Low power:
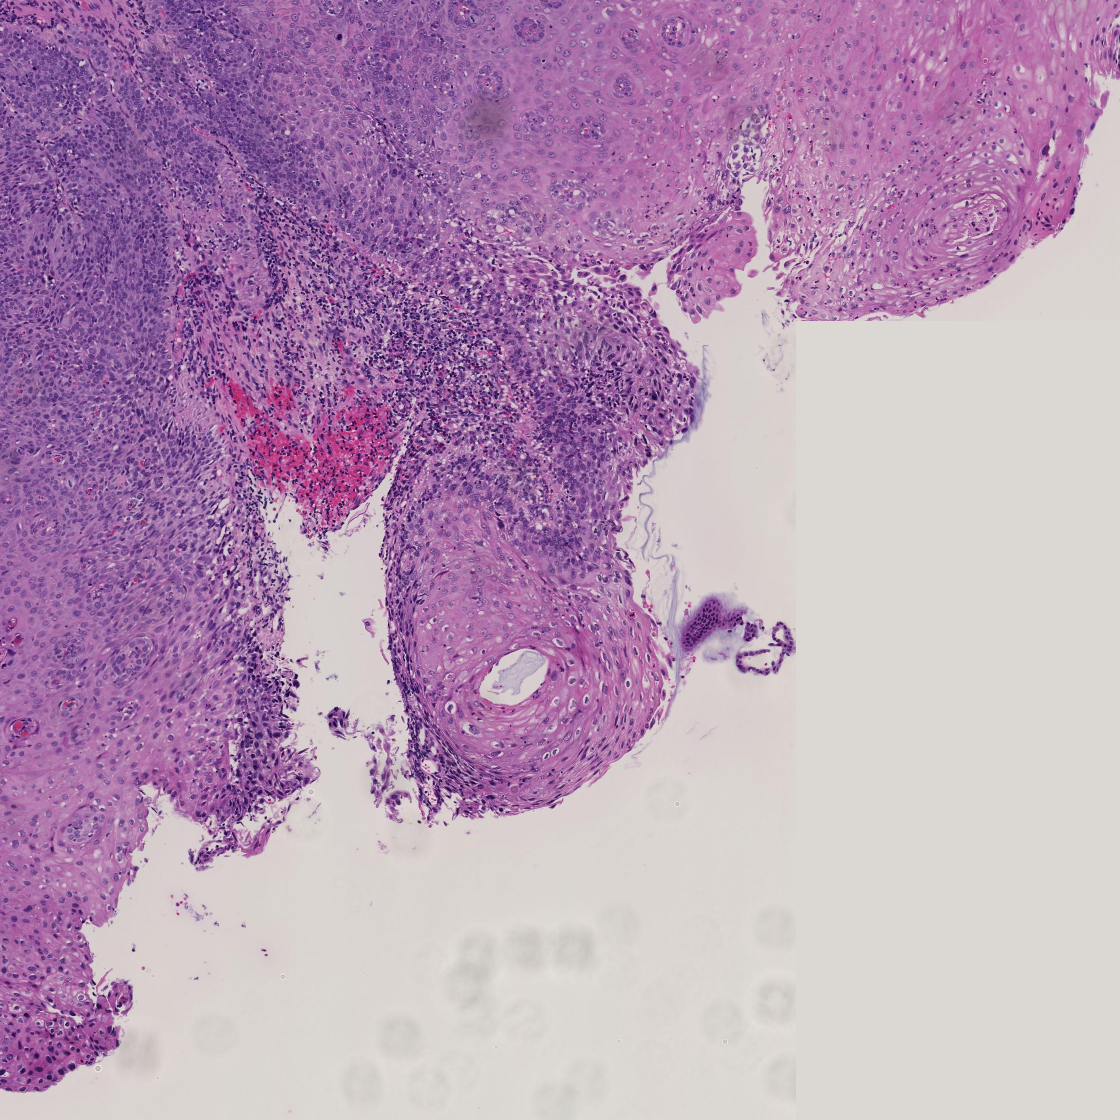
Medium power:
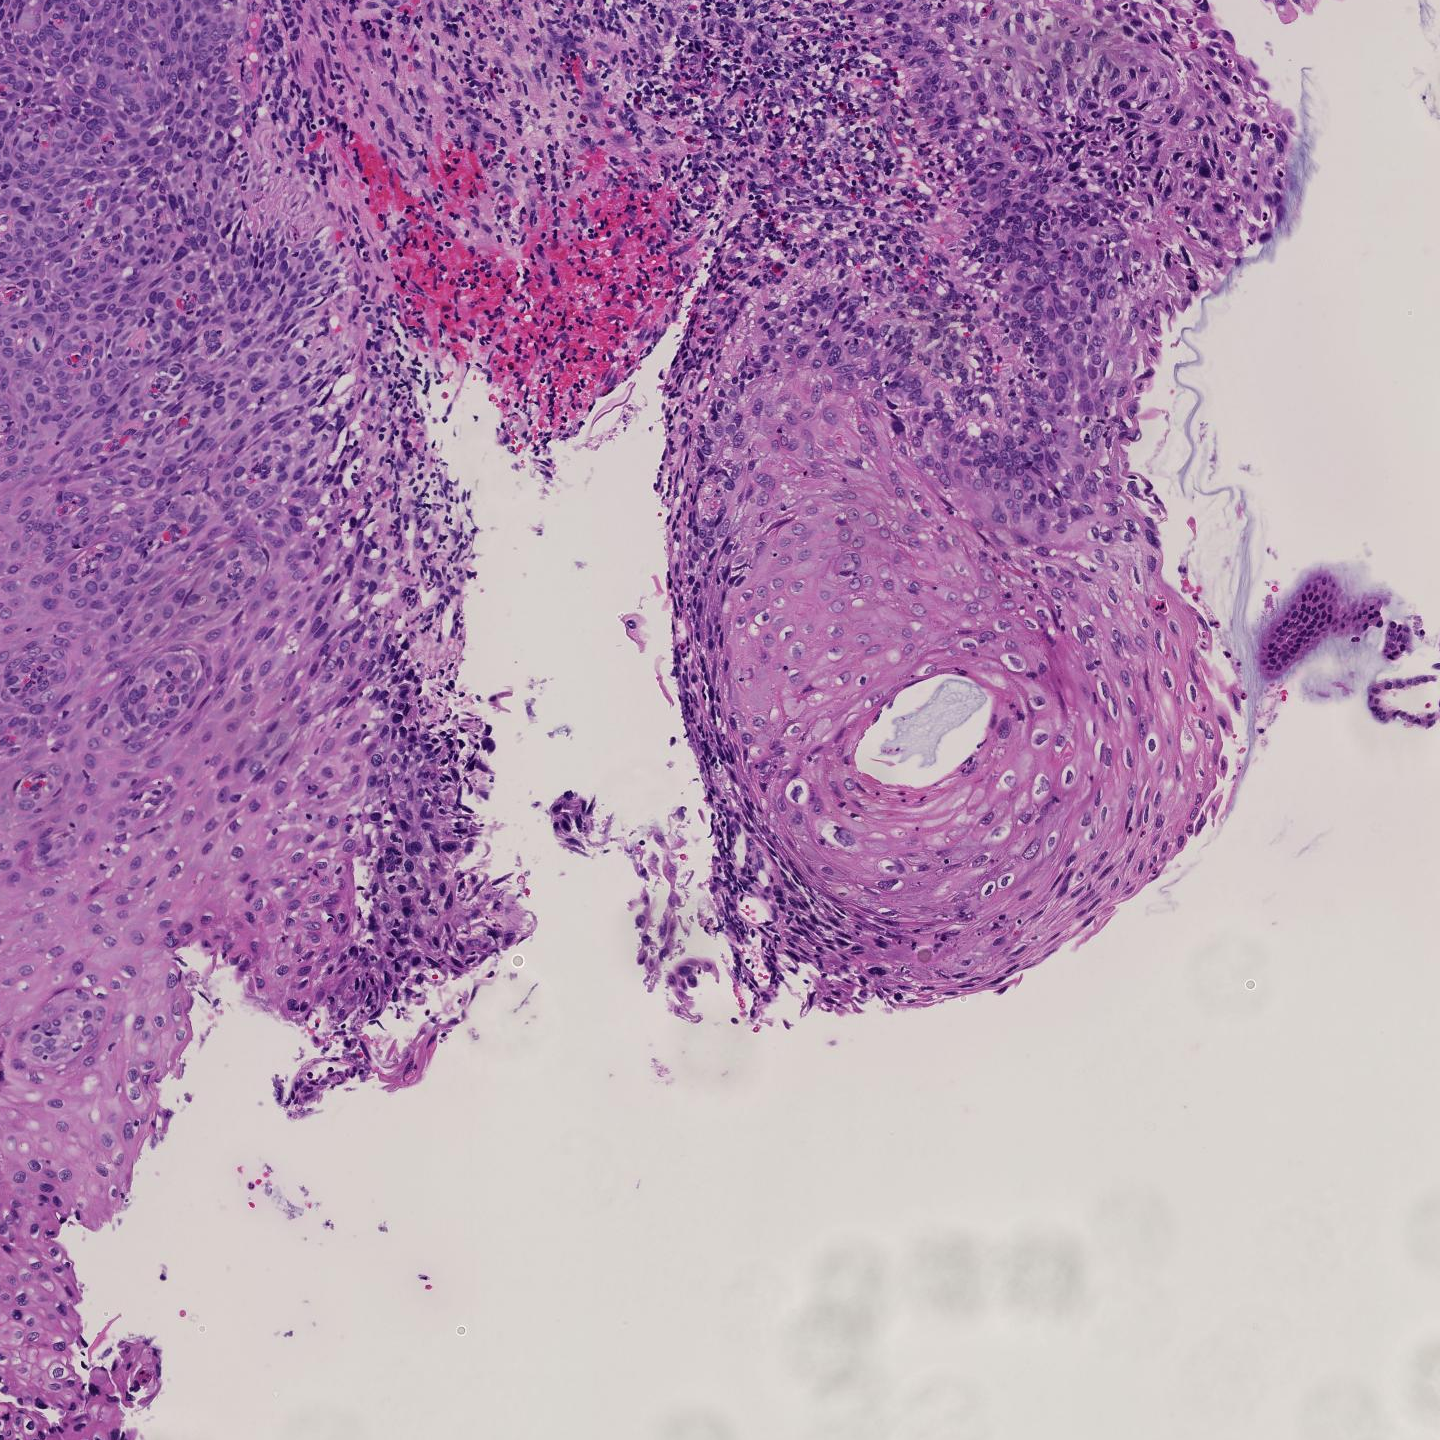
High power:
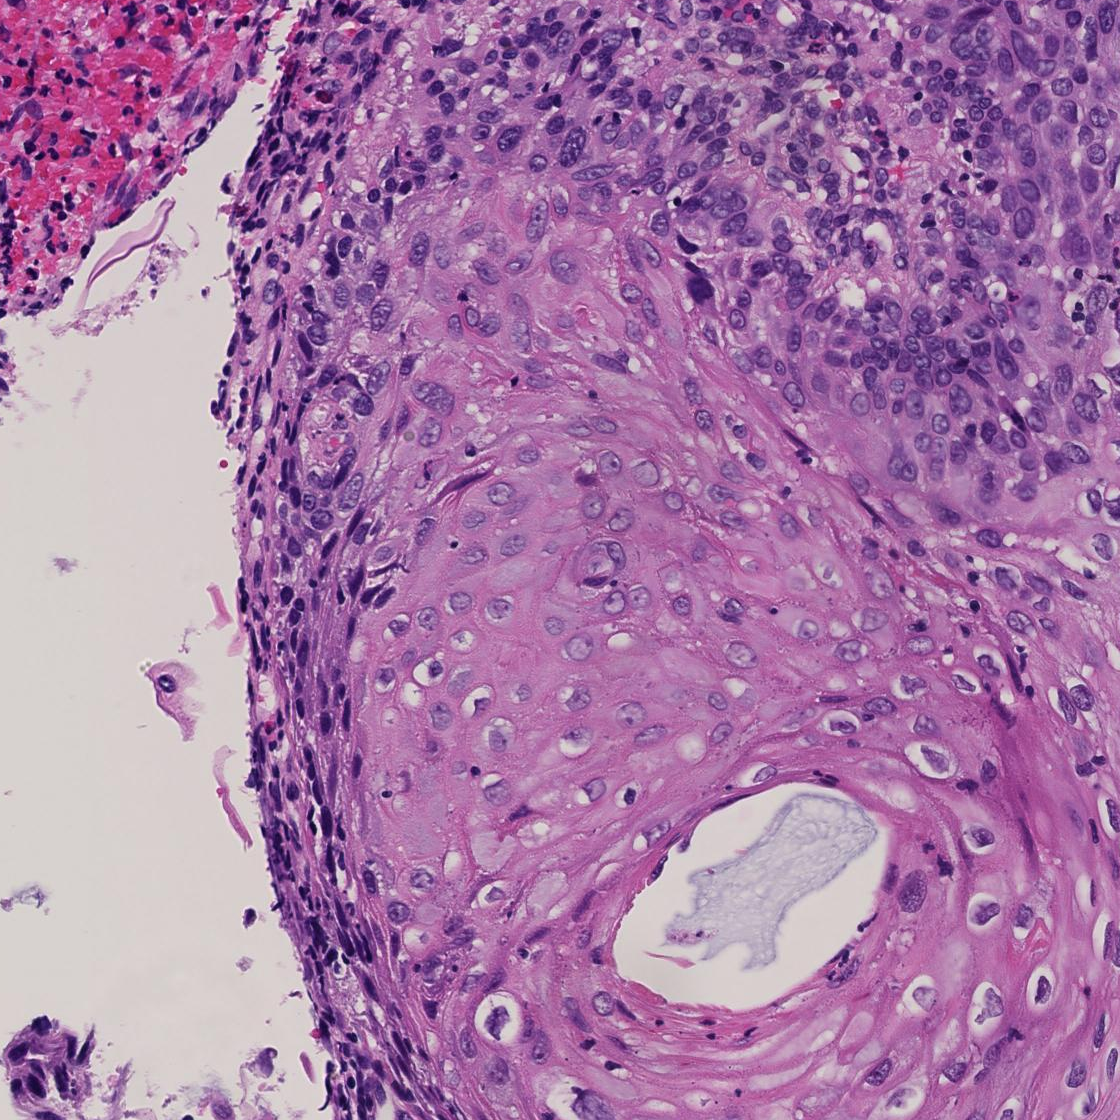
Cervical biopsy.
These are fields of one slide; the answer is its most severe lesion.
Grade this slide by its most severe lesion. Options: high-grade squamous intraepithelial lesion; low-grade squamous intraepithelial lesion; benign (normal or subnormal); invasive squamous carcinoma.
Low-grade squamous intraepithelial lesion.